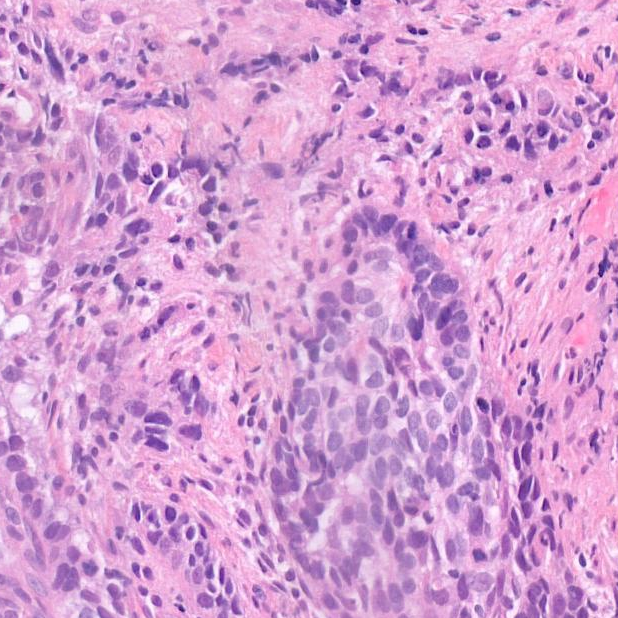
Biopsy of the uterine cervix.
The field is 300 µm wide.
Invasive cancer (squamous carcinoma).